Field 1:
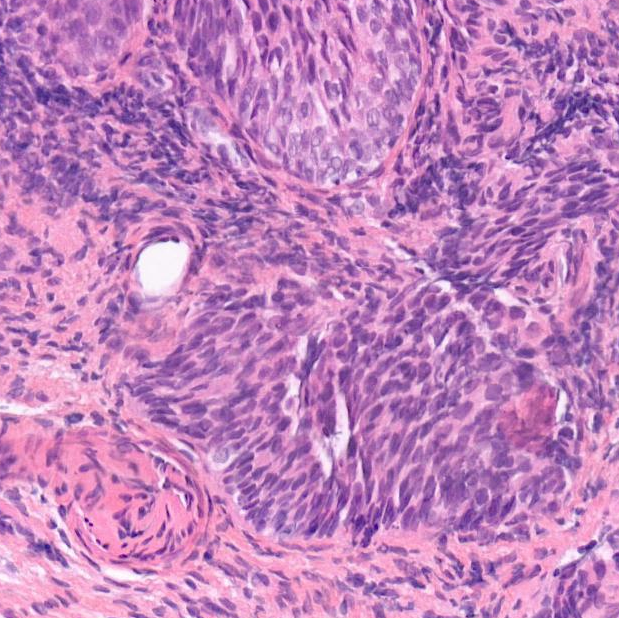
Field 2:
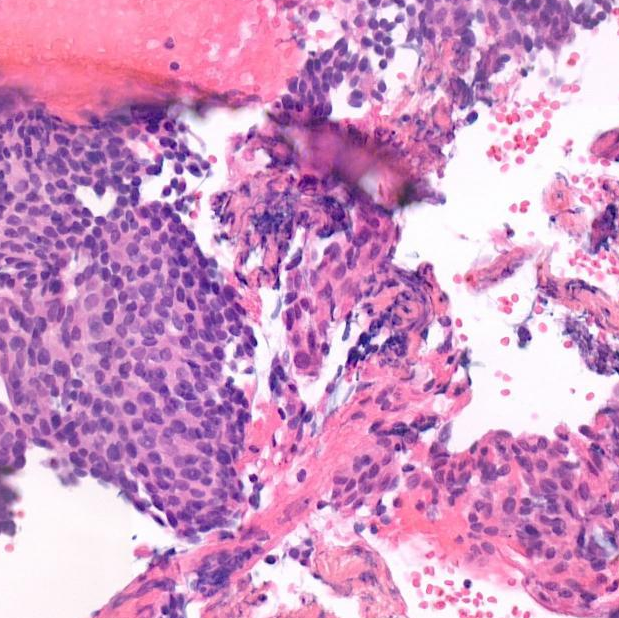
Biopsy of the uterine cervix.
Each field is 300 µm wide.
Field 1: invasive cancer (squamous carcinoma).
Field 2: invasive cancer (squamous carcinoma).